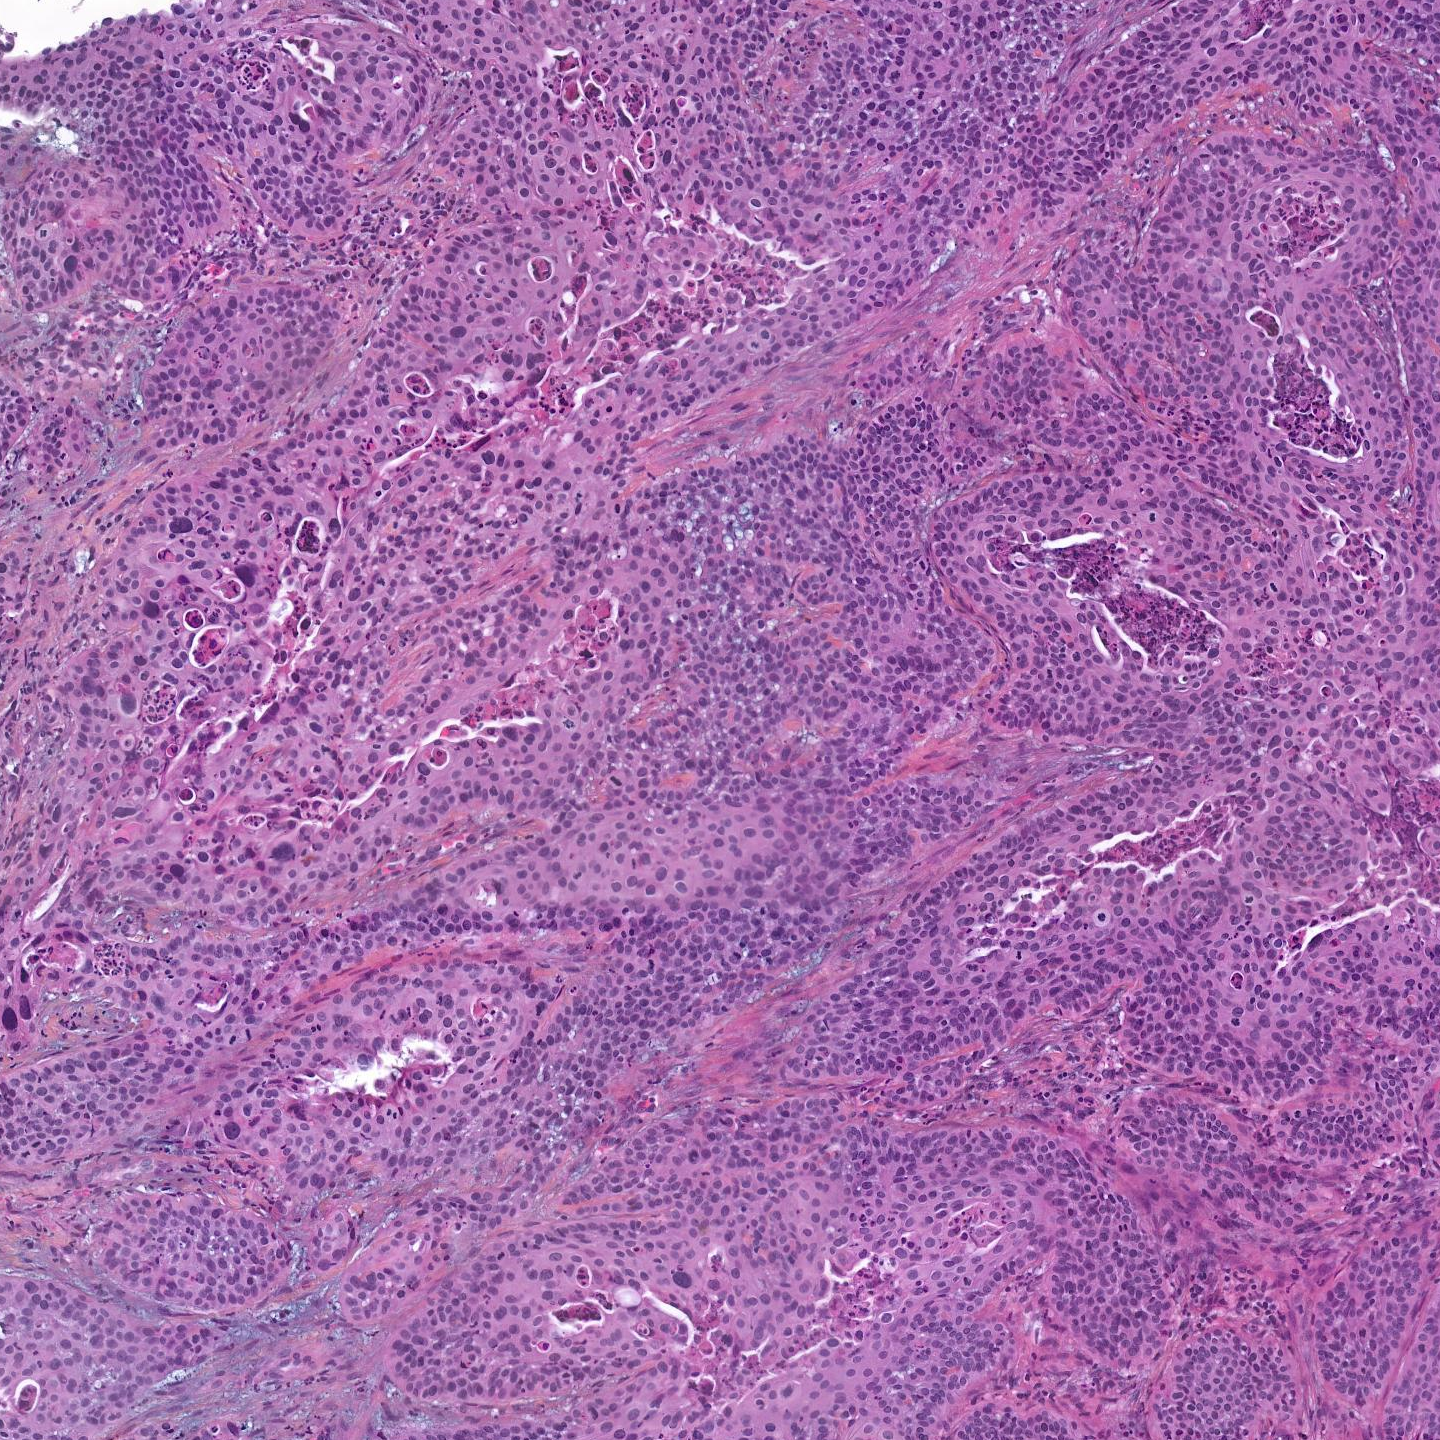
Biopsy of the uterine cervix.
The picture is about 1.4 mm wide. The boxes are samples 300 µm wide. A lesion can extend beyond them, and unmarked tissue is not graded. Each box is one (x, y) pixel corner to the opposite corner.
Invasive cancer (squamous carcinoma): (406, 0) to (715, 158); (98, 819) to (408, 1129); (1082, 916) to (1391, 1225)